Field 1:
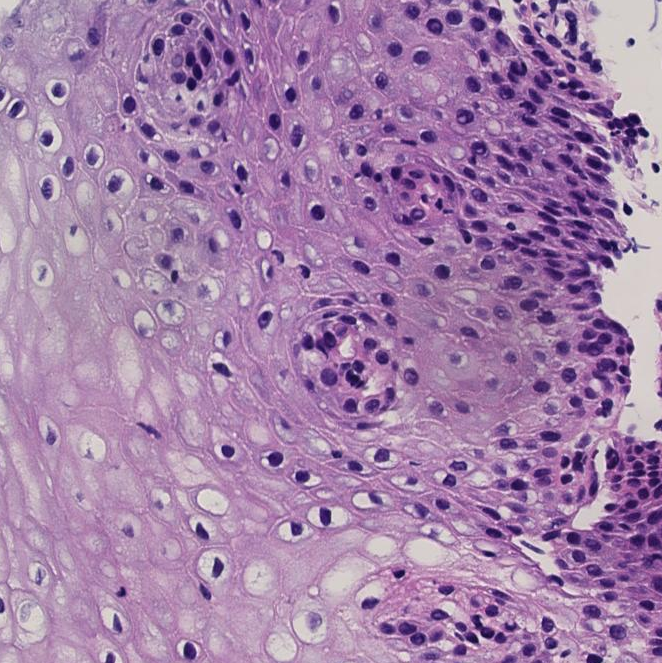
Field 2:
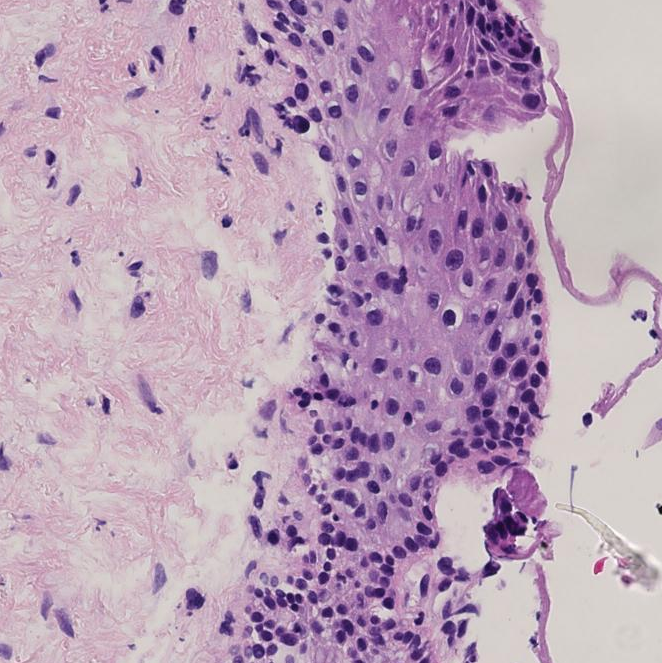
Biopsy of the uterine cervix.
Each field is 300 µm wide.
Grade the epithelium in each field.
Field 1: benign.
Field 2: benign.